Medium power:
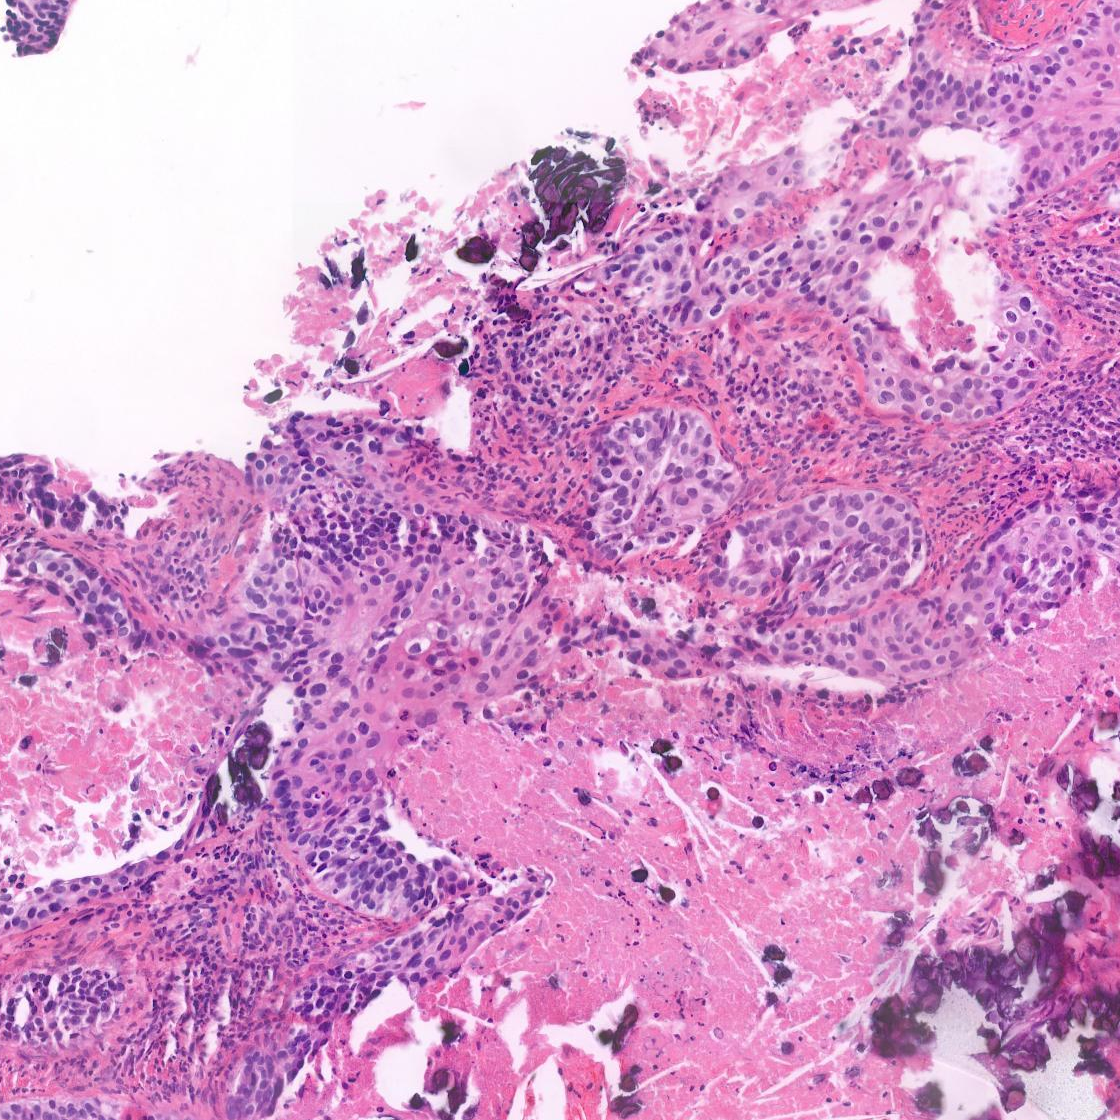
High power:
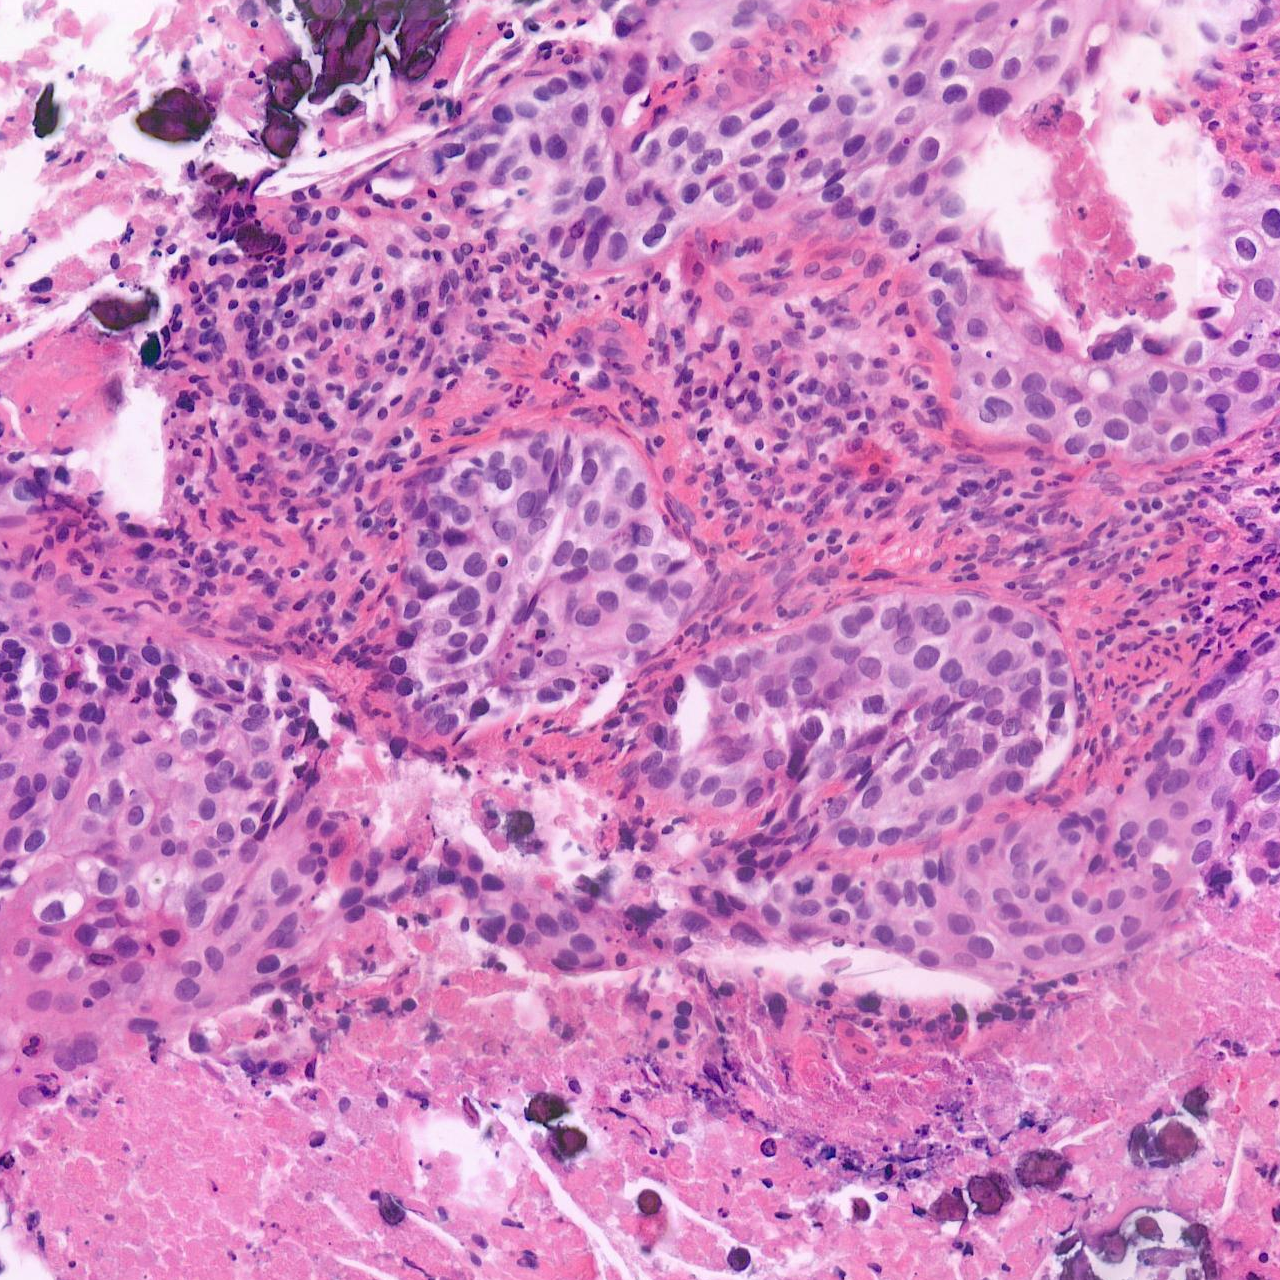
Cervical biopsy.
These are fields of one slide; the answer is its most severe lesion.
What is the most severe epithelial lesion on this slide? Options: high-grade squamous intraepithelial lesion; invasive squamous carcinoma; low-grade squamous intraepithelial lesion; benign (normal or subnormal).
Invasive squamous carcinoma.